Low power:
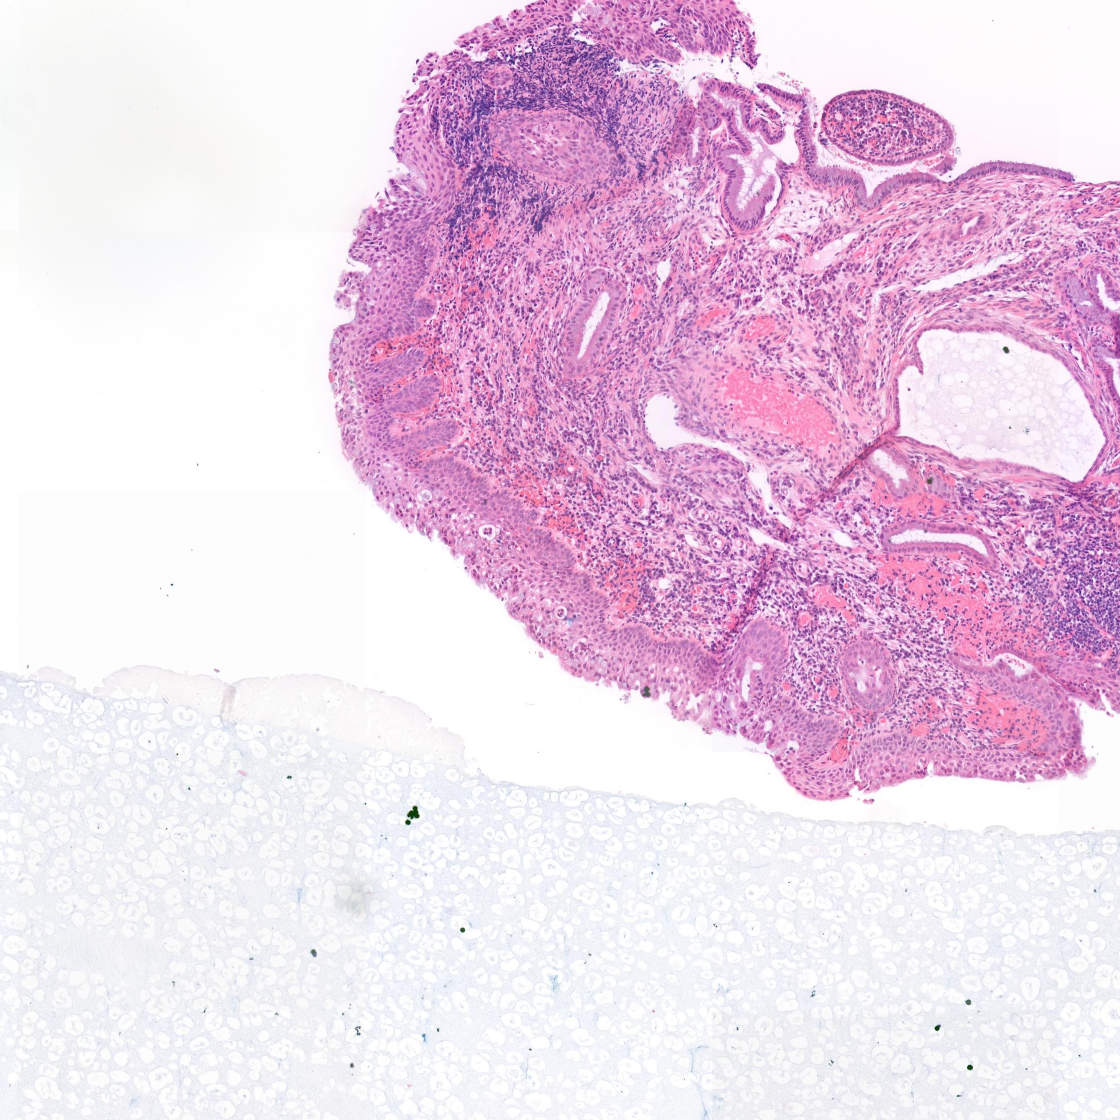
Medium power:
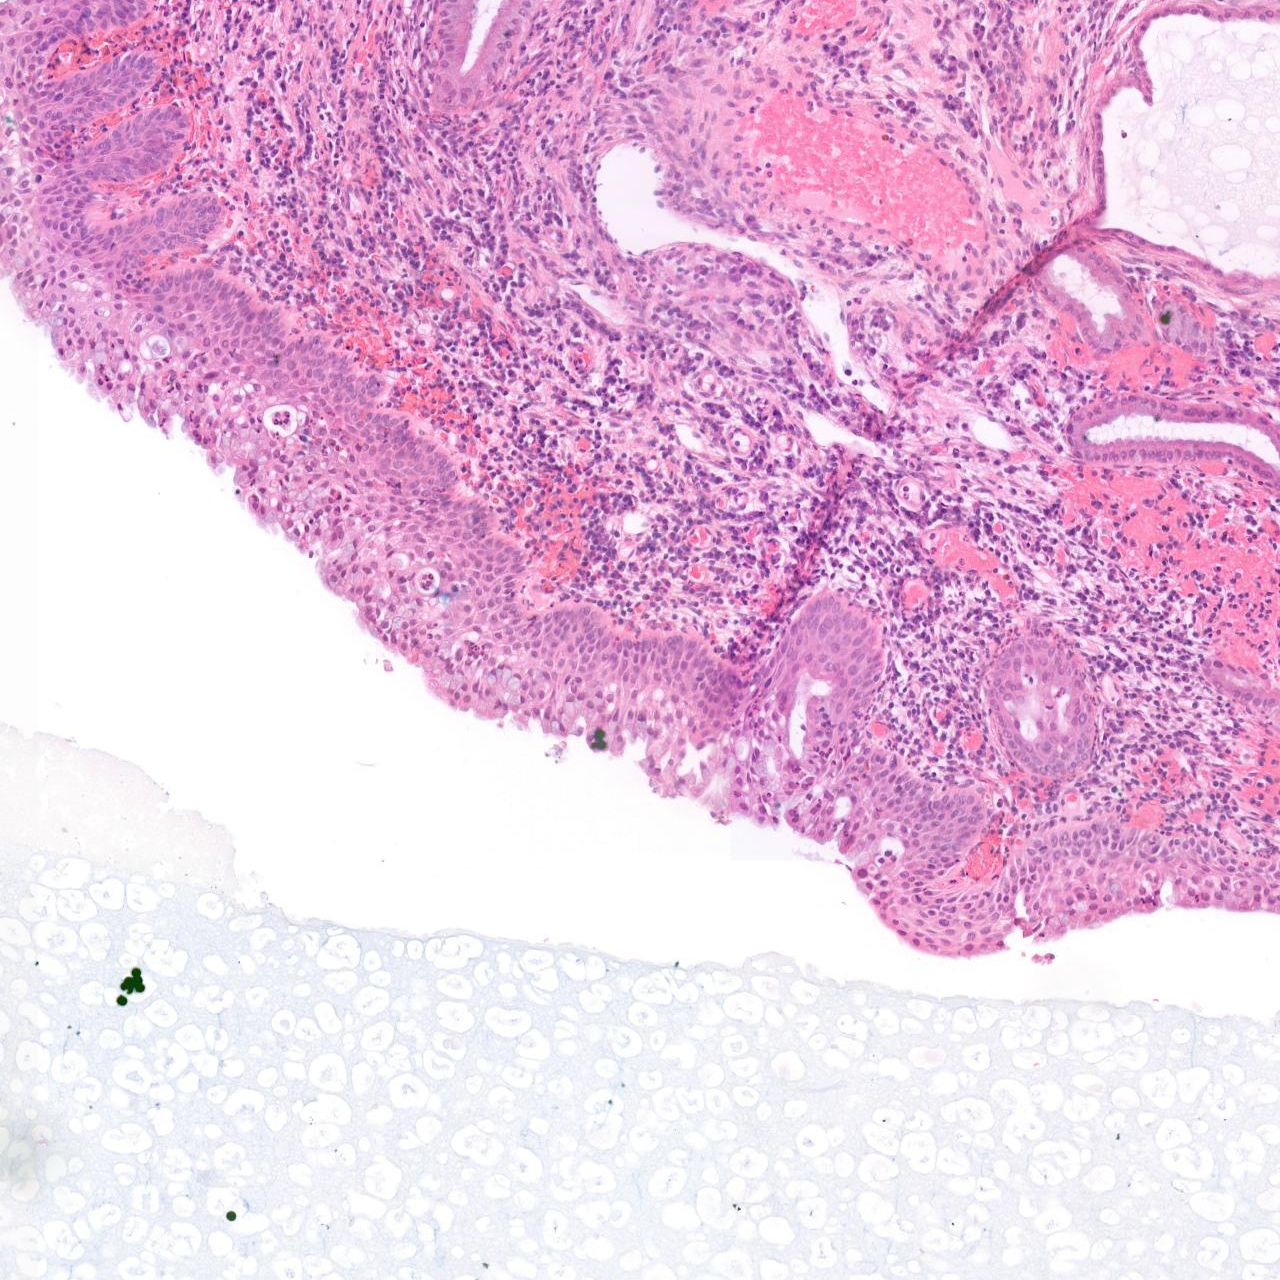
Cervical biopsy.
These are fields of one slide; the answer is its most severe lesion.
Slide grade: benign (normal or subnormal).